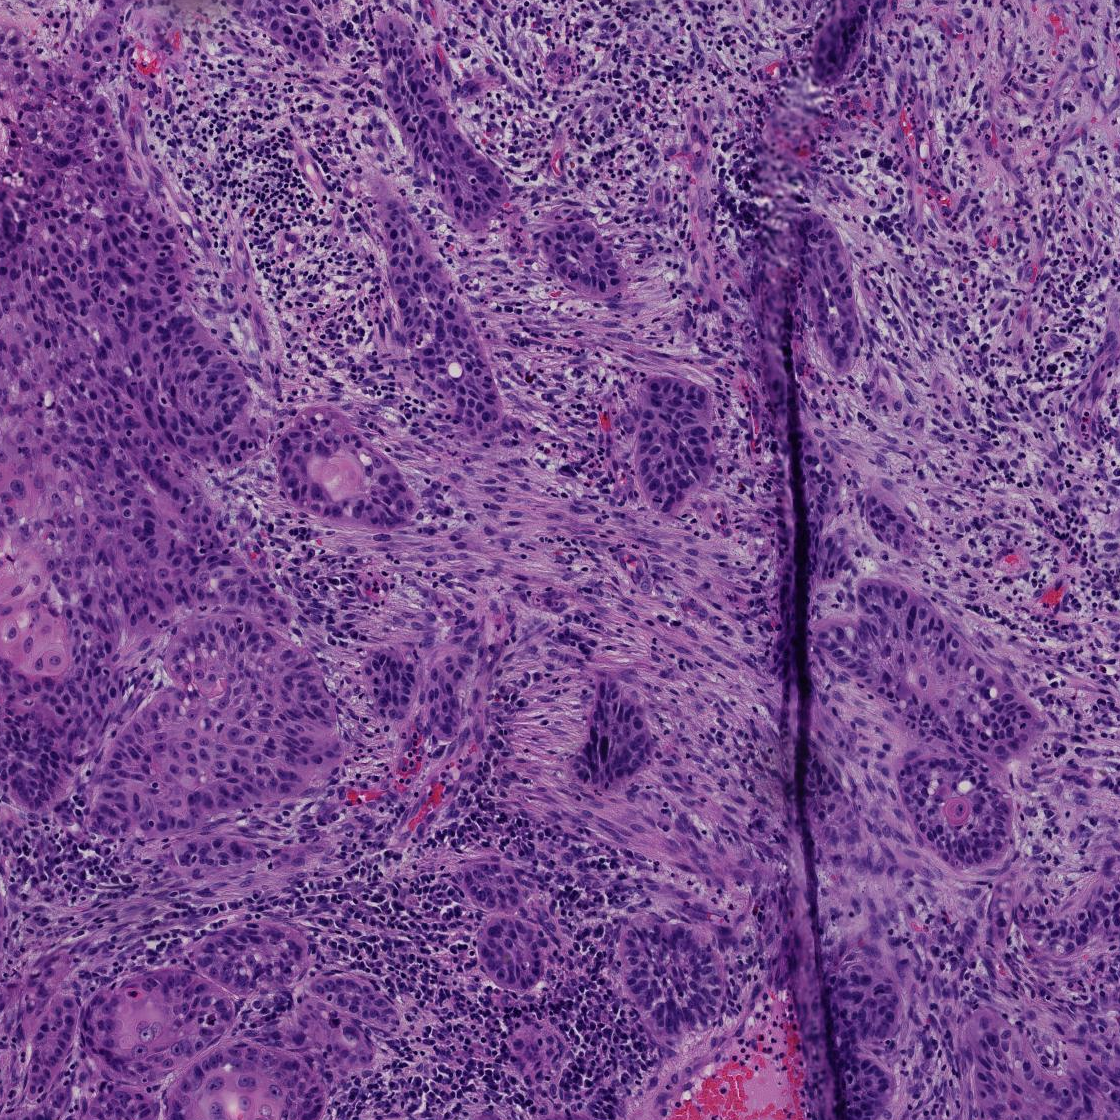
Biopsy of the uterine cervix.
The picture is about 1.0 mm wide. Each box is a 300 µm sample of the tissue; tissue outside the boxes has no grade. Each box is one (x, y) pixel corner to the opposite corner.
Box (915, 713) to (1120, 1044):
Invasive cancer (squamous carcinoma).
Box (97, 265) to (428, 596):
Invasive cancer (squamous carcinoma).
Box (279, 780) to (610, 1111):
Invasive cancer (squamous carcinoma).